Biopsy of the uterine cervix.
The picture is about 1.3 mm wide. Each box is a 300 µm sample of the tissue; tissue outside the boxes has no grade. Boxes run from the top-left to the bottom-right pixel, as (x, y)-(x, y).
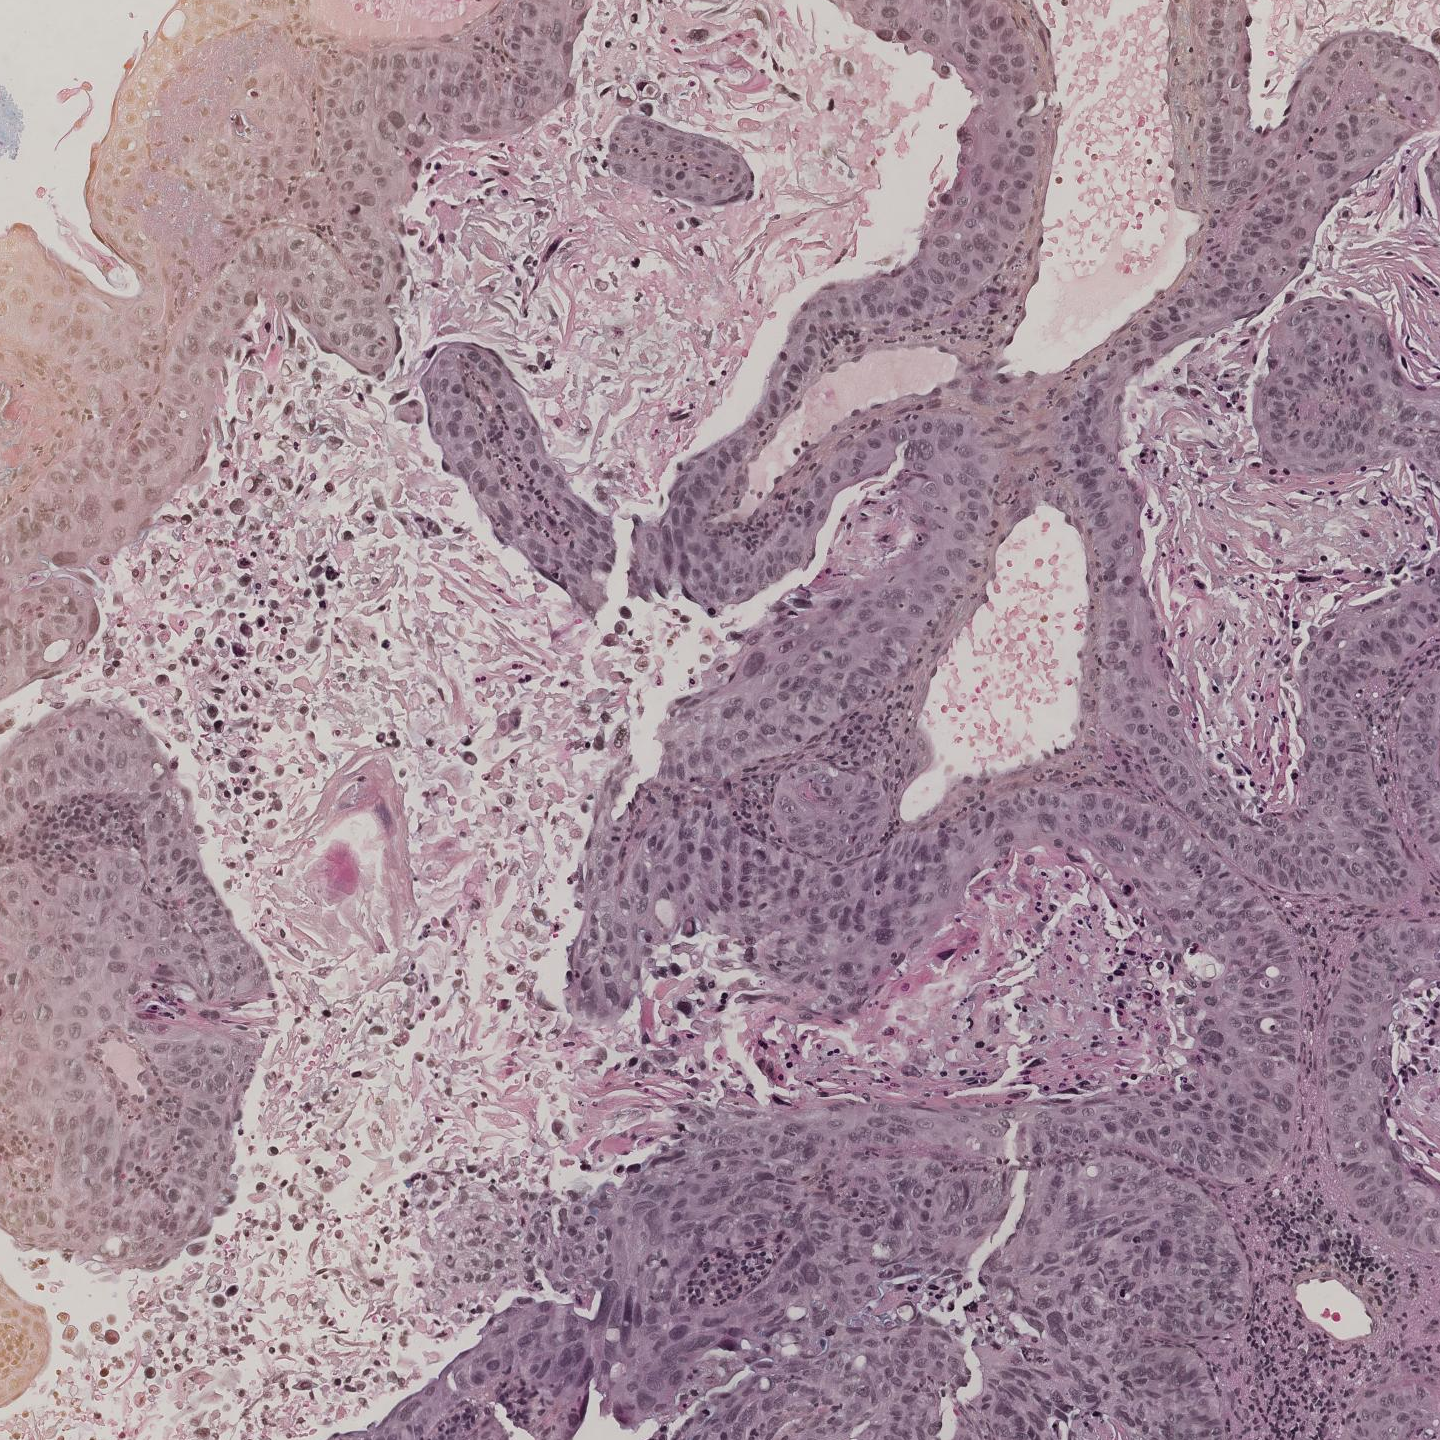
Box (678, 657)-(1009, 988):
Invasive cancer (squamous carcinoma).